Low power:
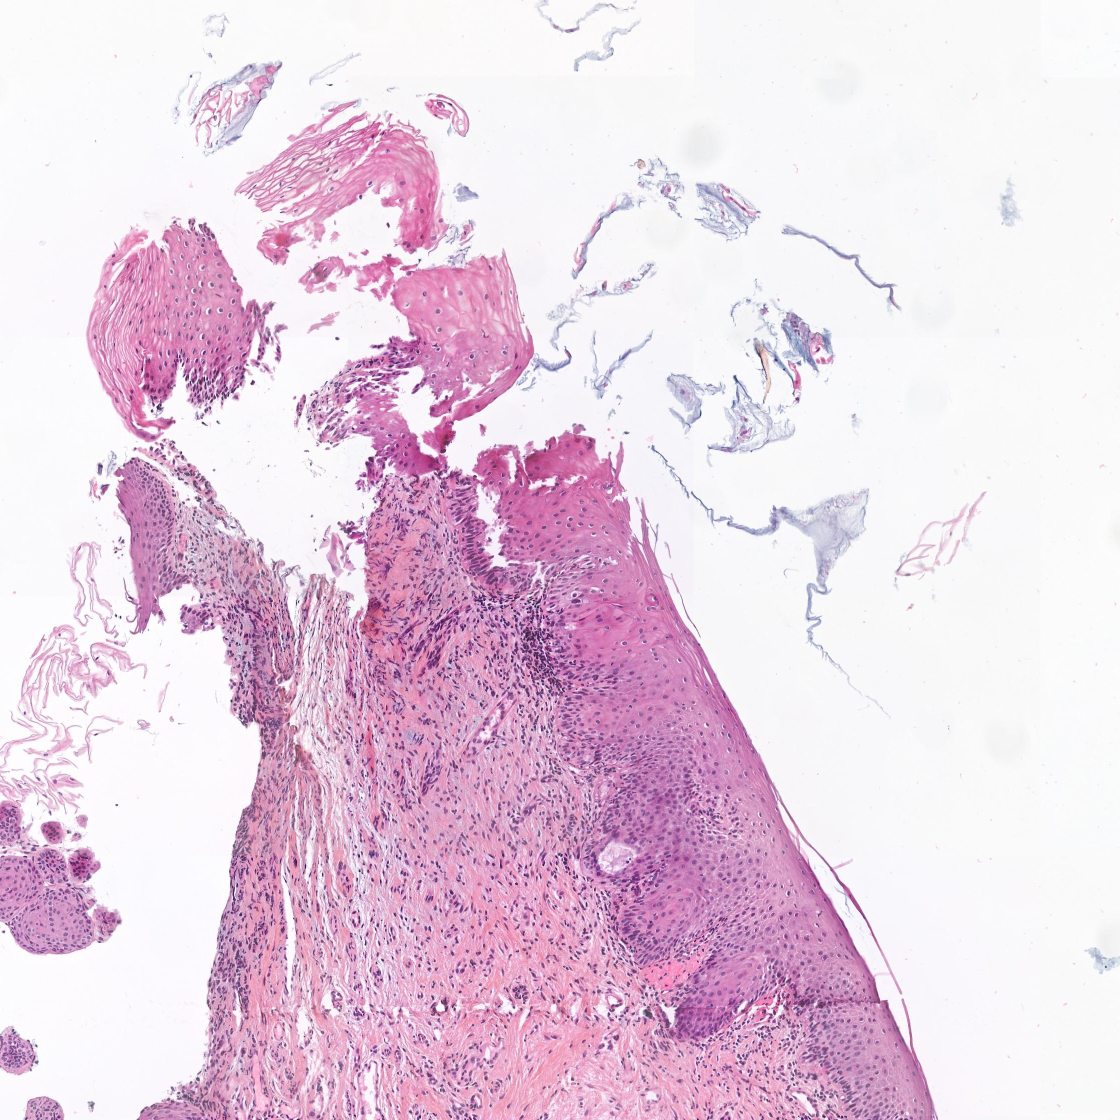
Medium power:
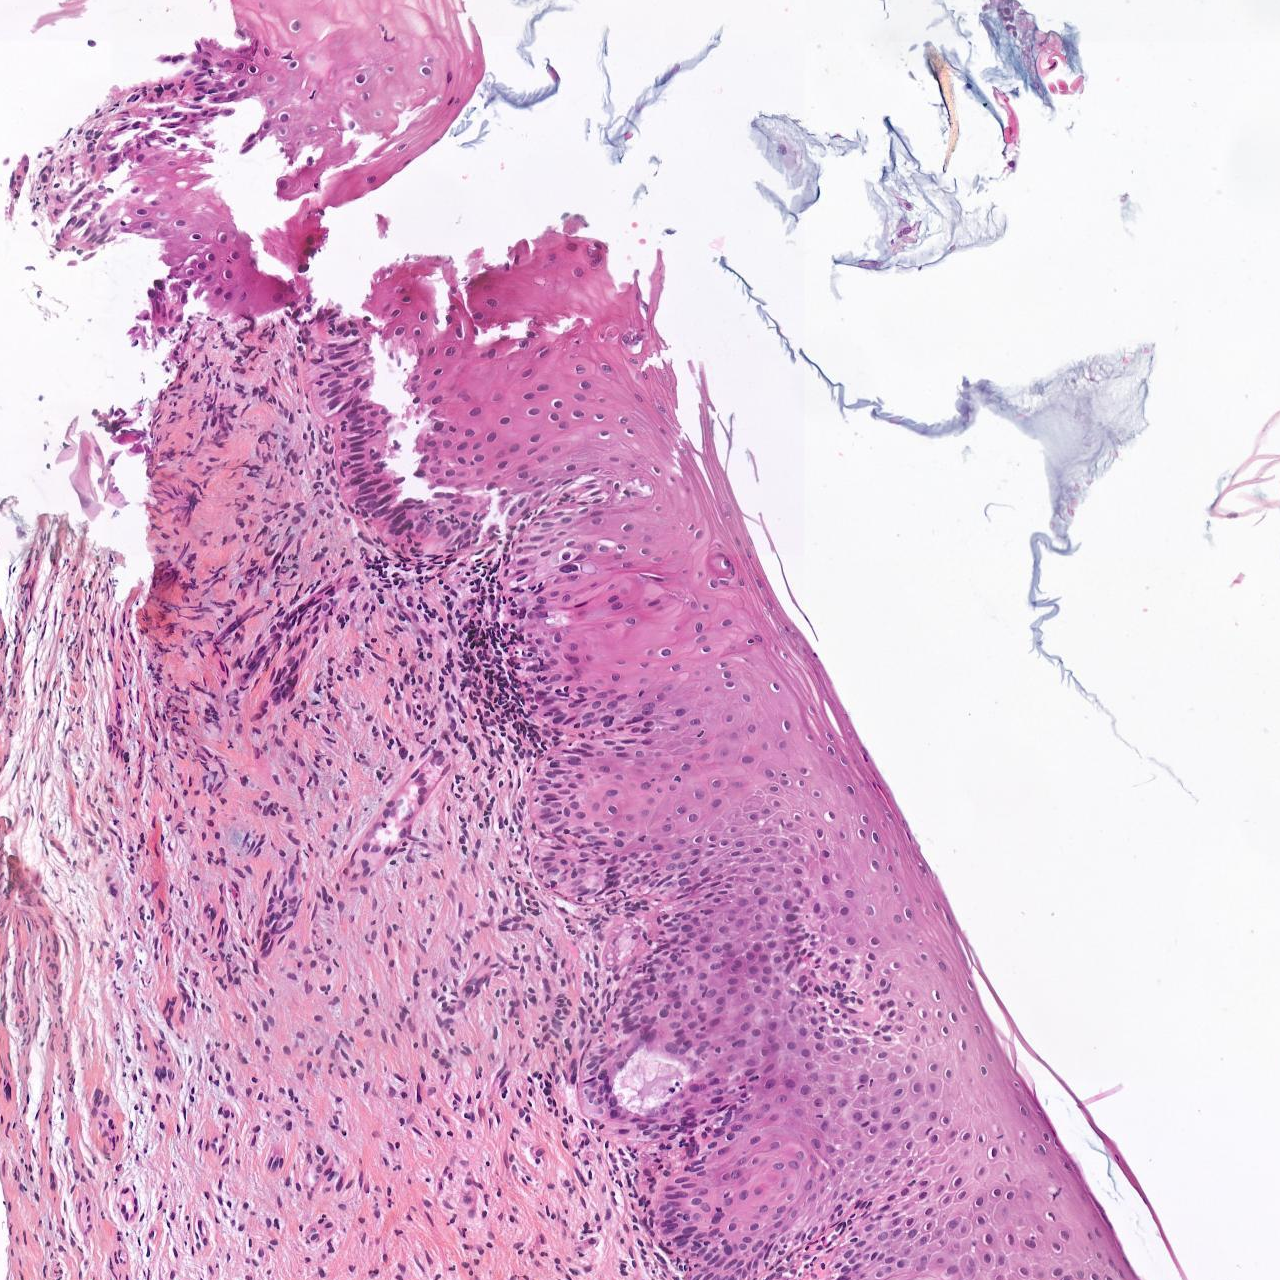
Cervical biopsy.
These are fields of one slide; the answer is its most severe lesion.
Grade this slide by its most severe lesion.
Most severe finding on the slide: benign.